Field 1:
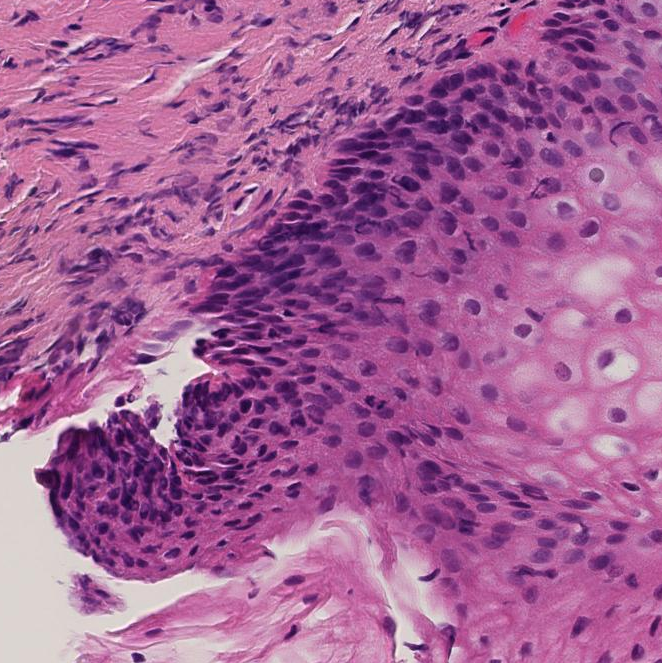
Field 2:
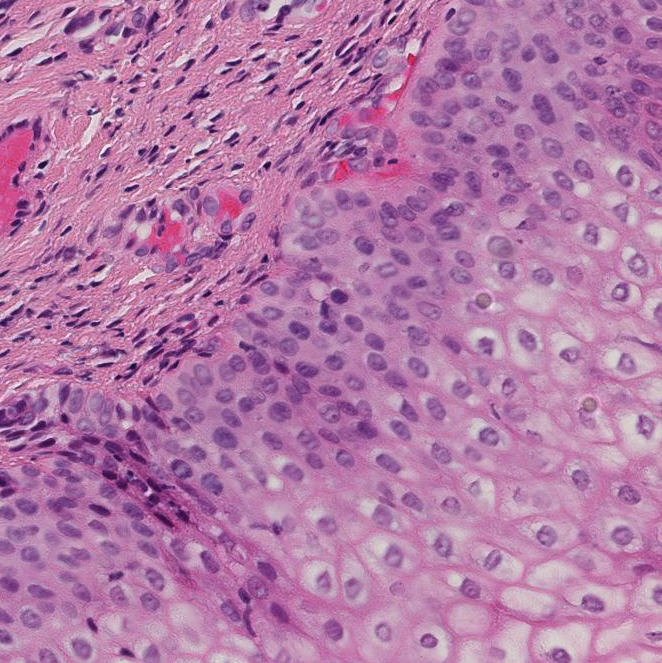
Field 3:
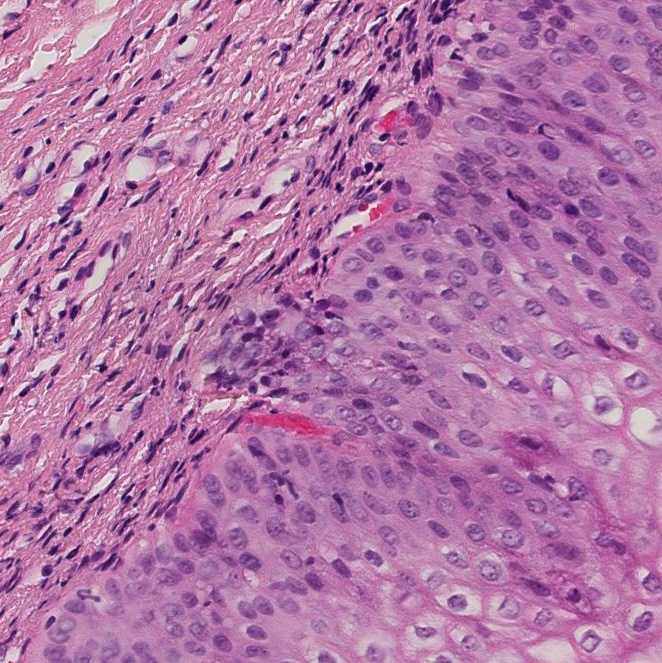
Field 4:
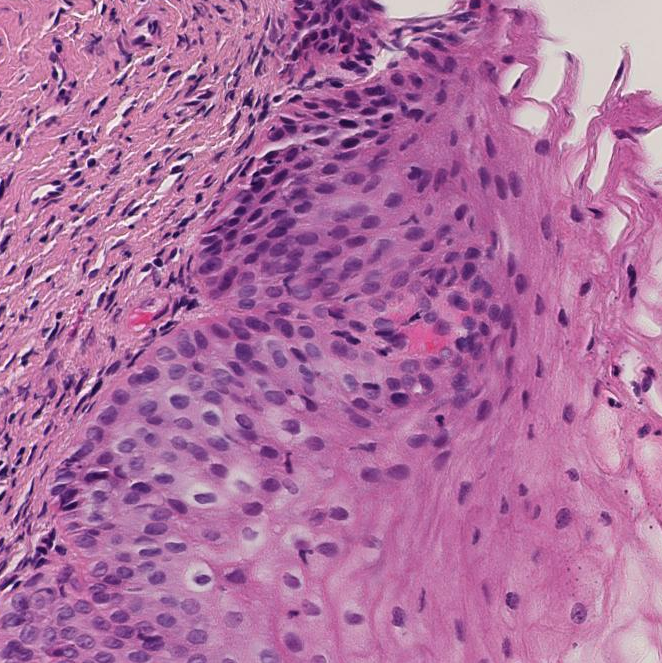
Biopsy of the uterine cervix.
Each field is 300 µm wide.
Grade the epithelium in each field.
Field 1: benign (normal or subnormal).
Field 2: benign (normal or subnormal).
Field 3: benign (normal or subnormal).
Field 4: benign (normal or subnormal).